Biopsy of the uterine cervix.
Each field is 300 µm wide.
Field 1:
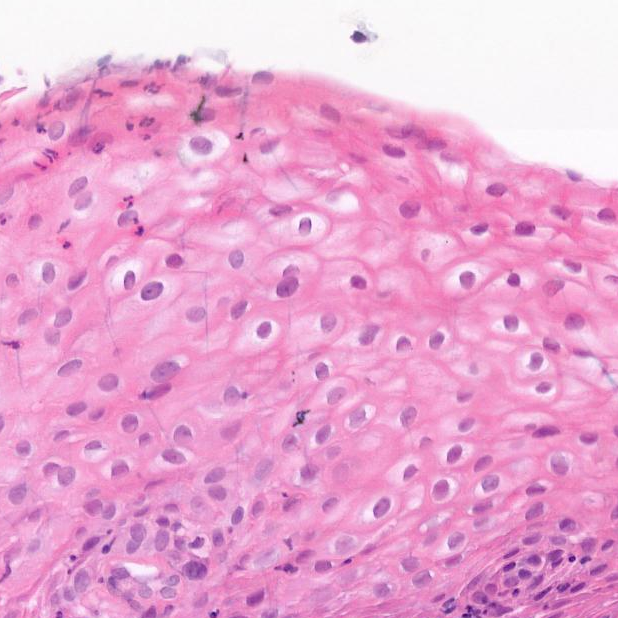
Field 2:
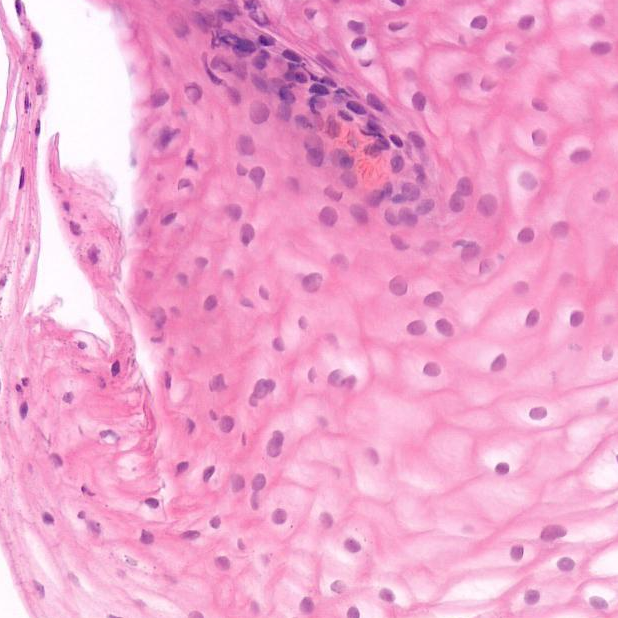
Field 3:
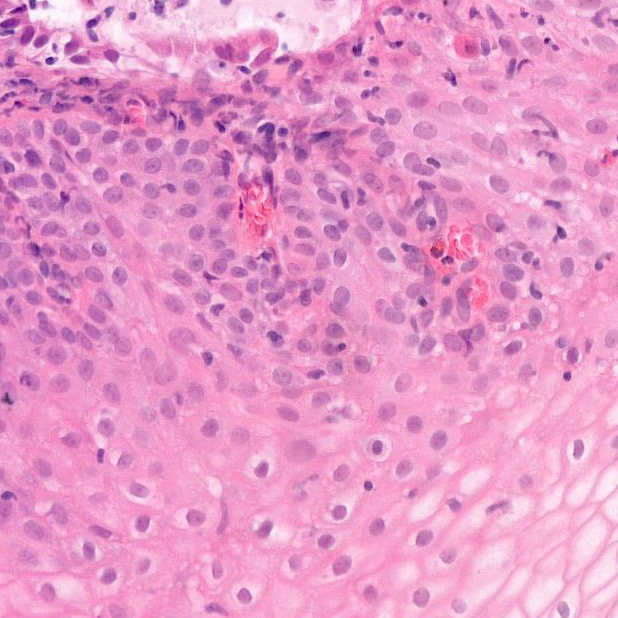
Field 1: benign.
Field 2: benign.
Field 3: benign.